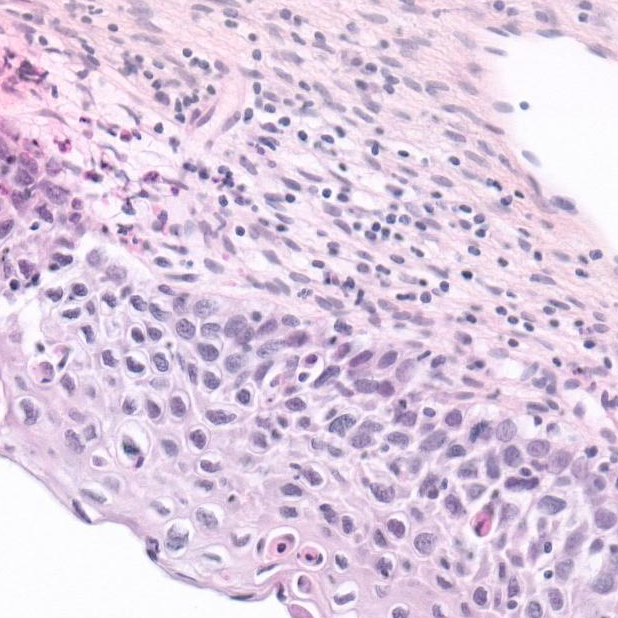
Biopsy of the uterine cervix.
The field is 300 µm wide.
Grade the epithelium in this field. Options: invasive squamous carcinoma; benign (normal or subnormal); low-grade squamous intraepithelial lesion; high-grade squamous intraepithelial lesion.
High-grade squamous intraepithelial lesion.